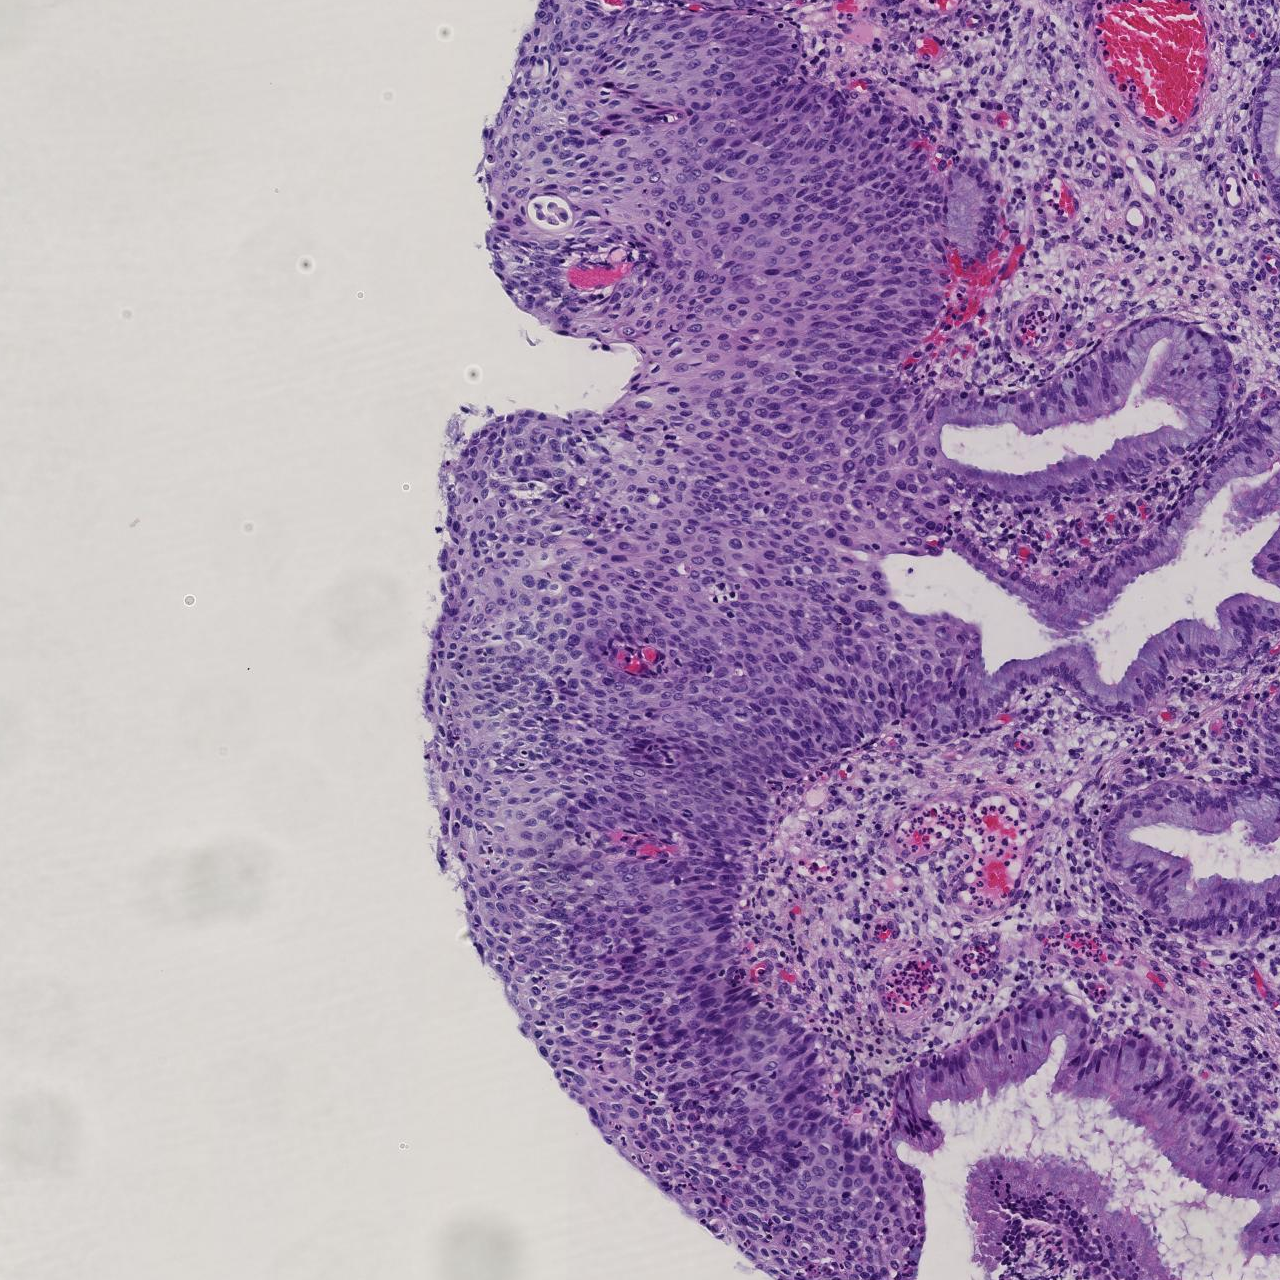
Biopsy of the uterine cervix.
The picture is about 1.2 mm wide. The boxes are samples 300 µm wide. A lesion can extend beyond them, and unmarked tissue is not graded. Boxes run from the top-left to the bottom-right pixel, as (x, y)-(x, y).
HSIL (high-grade squamous intraepithelial lesion): (777, 141)-(1109, 472); (583, 810)-(915, 1141)